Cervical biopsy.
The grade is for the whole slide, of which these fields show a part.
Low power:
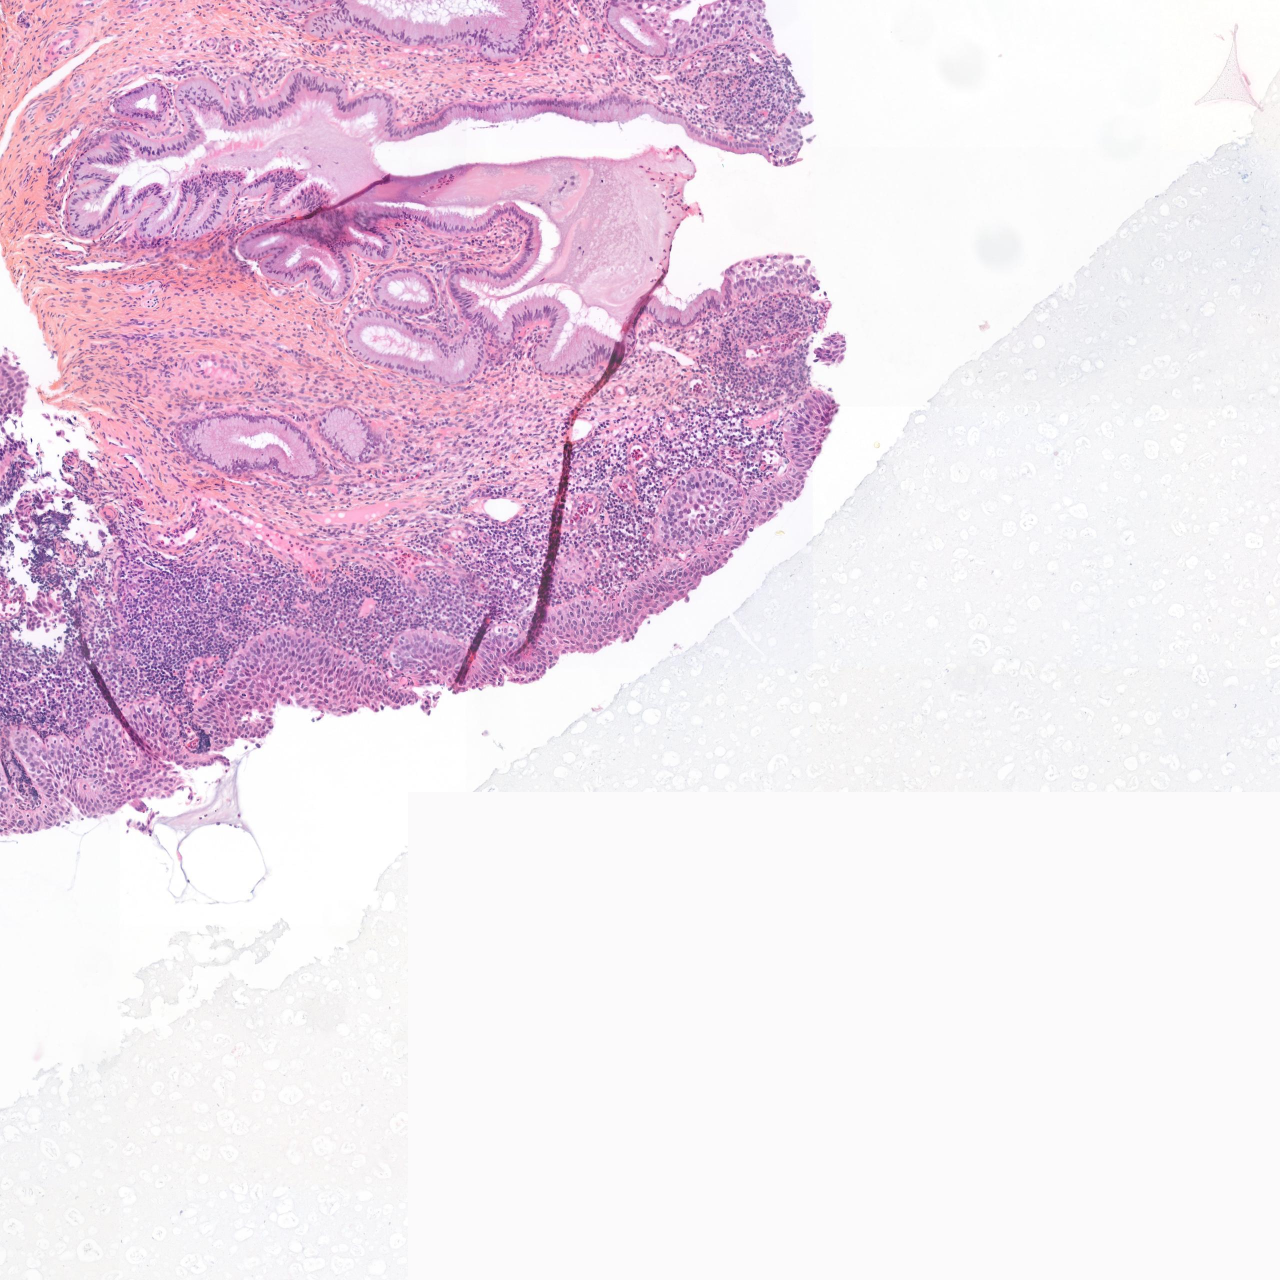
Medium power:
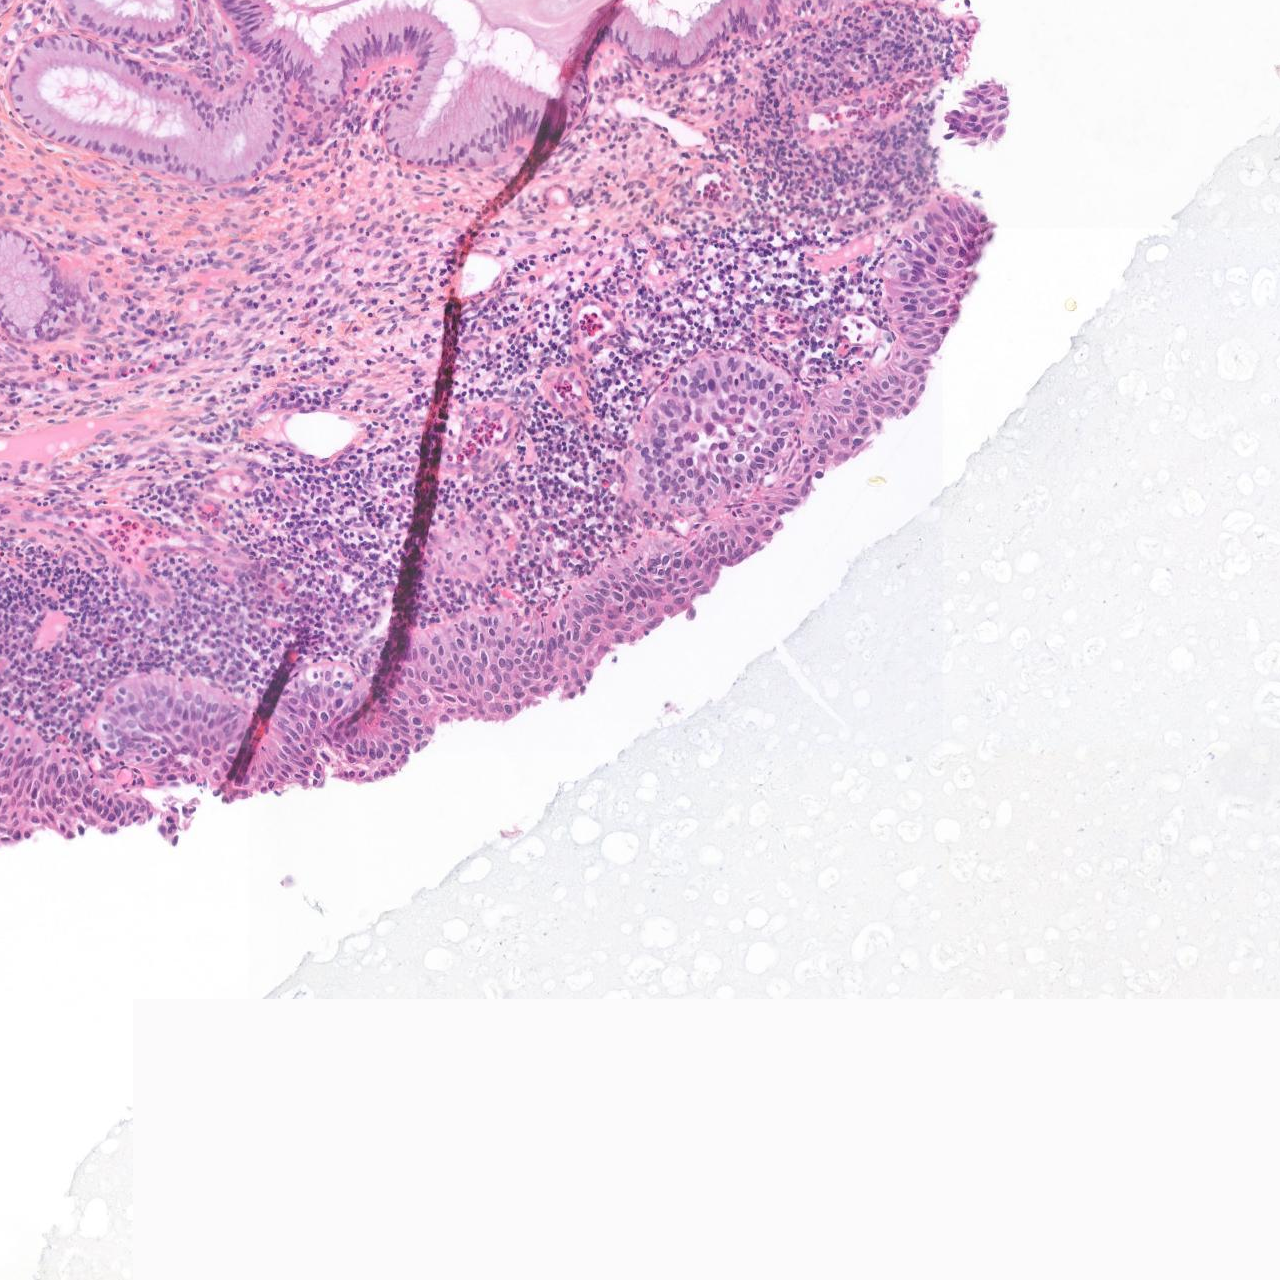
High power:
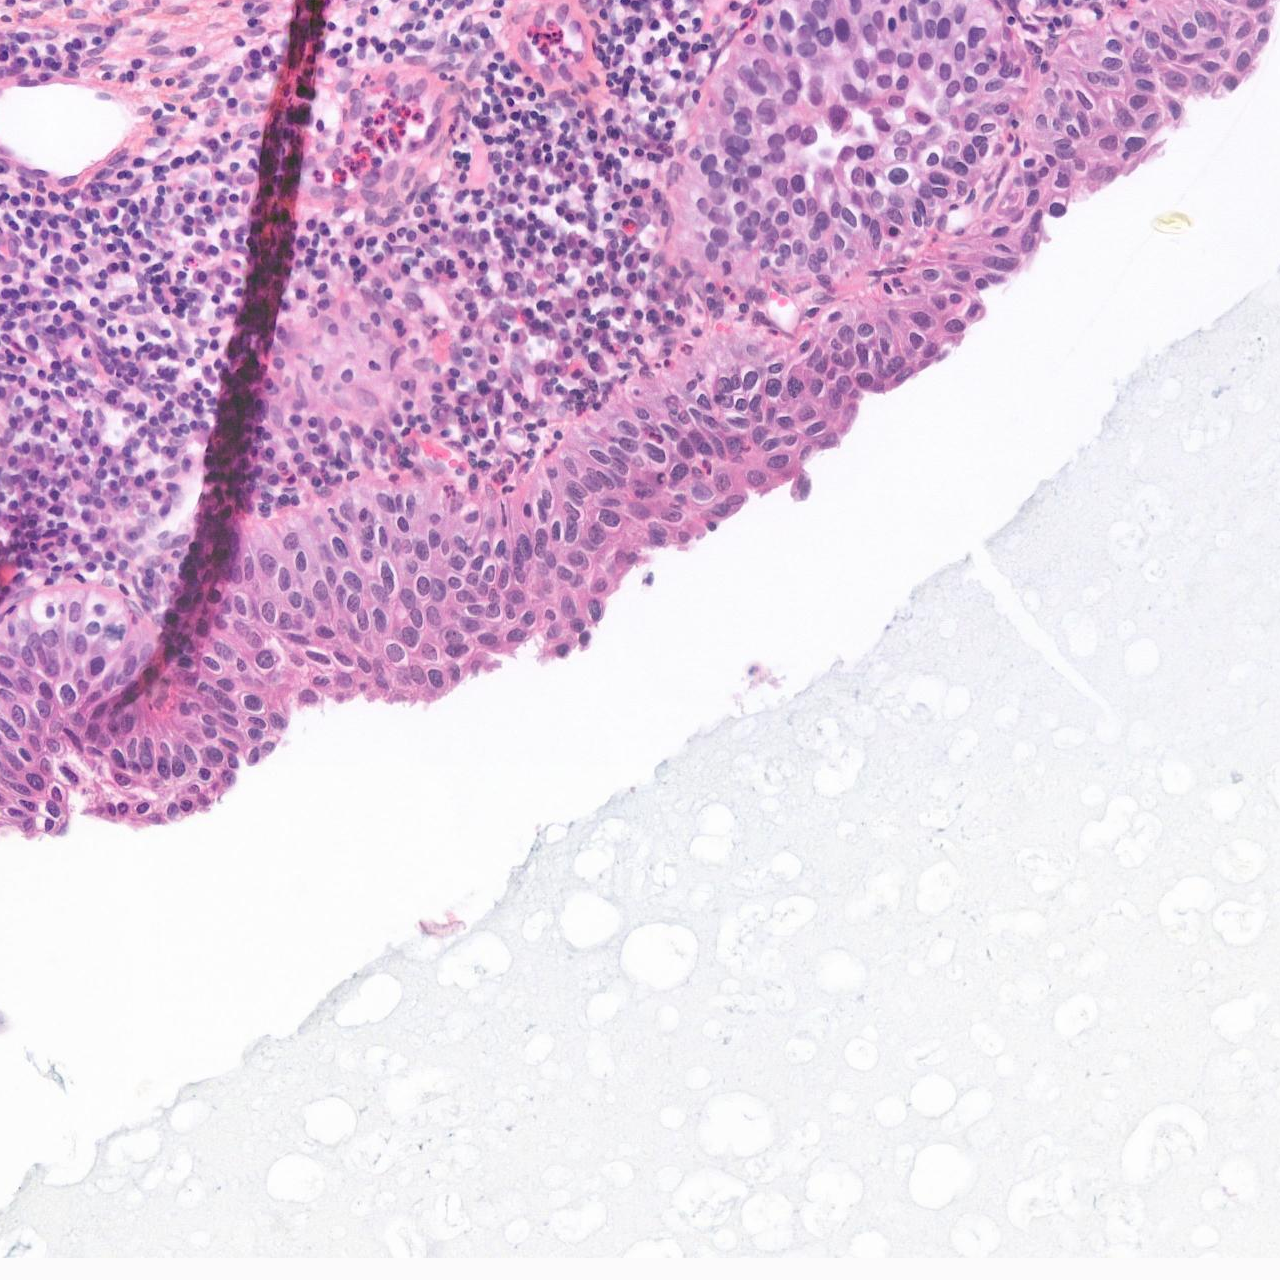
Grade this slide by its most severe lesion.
Most severe finding on the slide: high-grade squamous intraepithelial lesion.